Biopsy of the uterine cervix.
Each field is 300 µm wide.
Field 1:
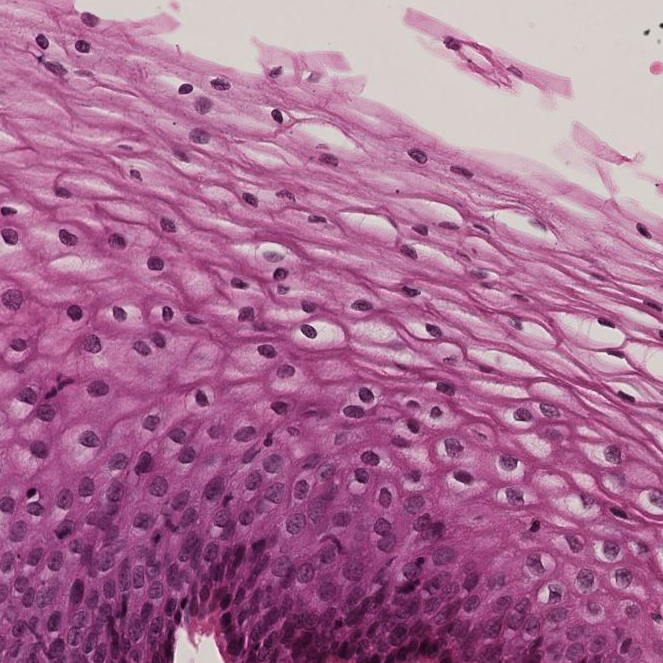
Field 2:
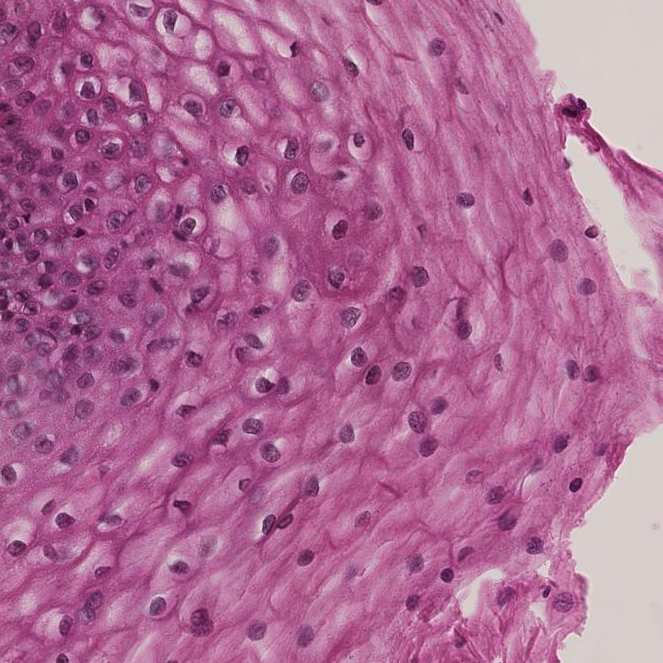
Field 1: benign (normal or subnormal).
Field 2: benign (normal or subnormal).